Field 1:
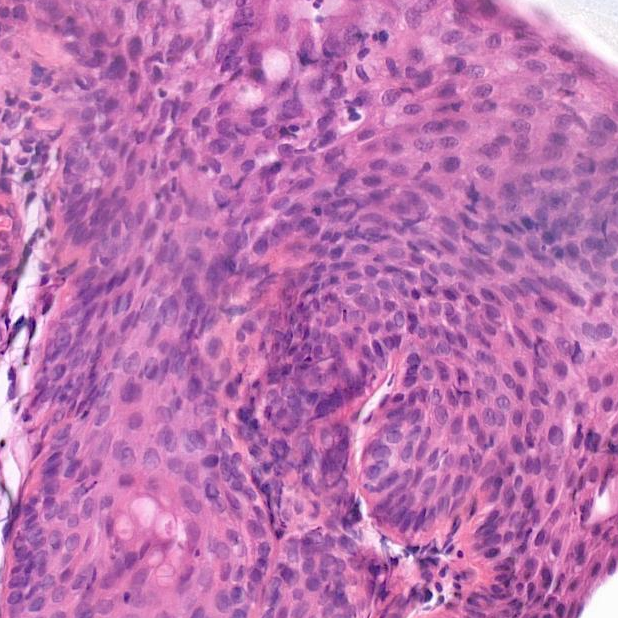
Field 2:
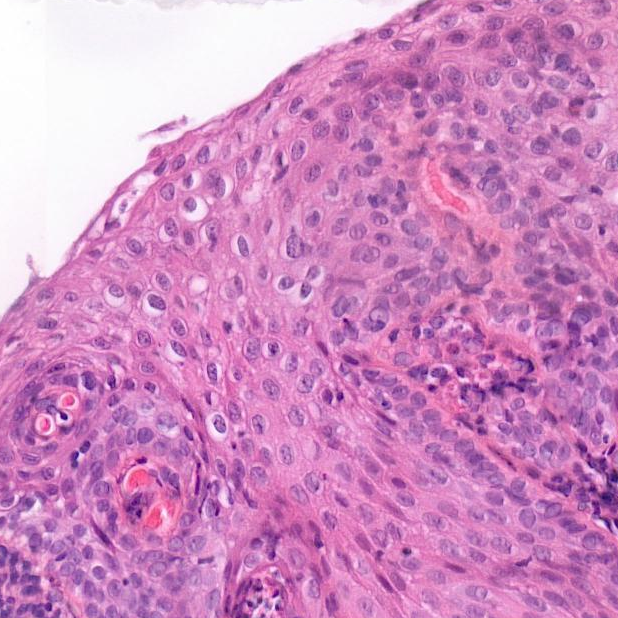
Biopsy of the uterine cervix.
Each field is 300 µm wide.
Field 1: low-grade squamous intraepithelial lesion.
Field 2: low-grade squamous intraepithelial lesion.